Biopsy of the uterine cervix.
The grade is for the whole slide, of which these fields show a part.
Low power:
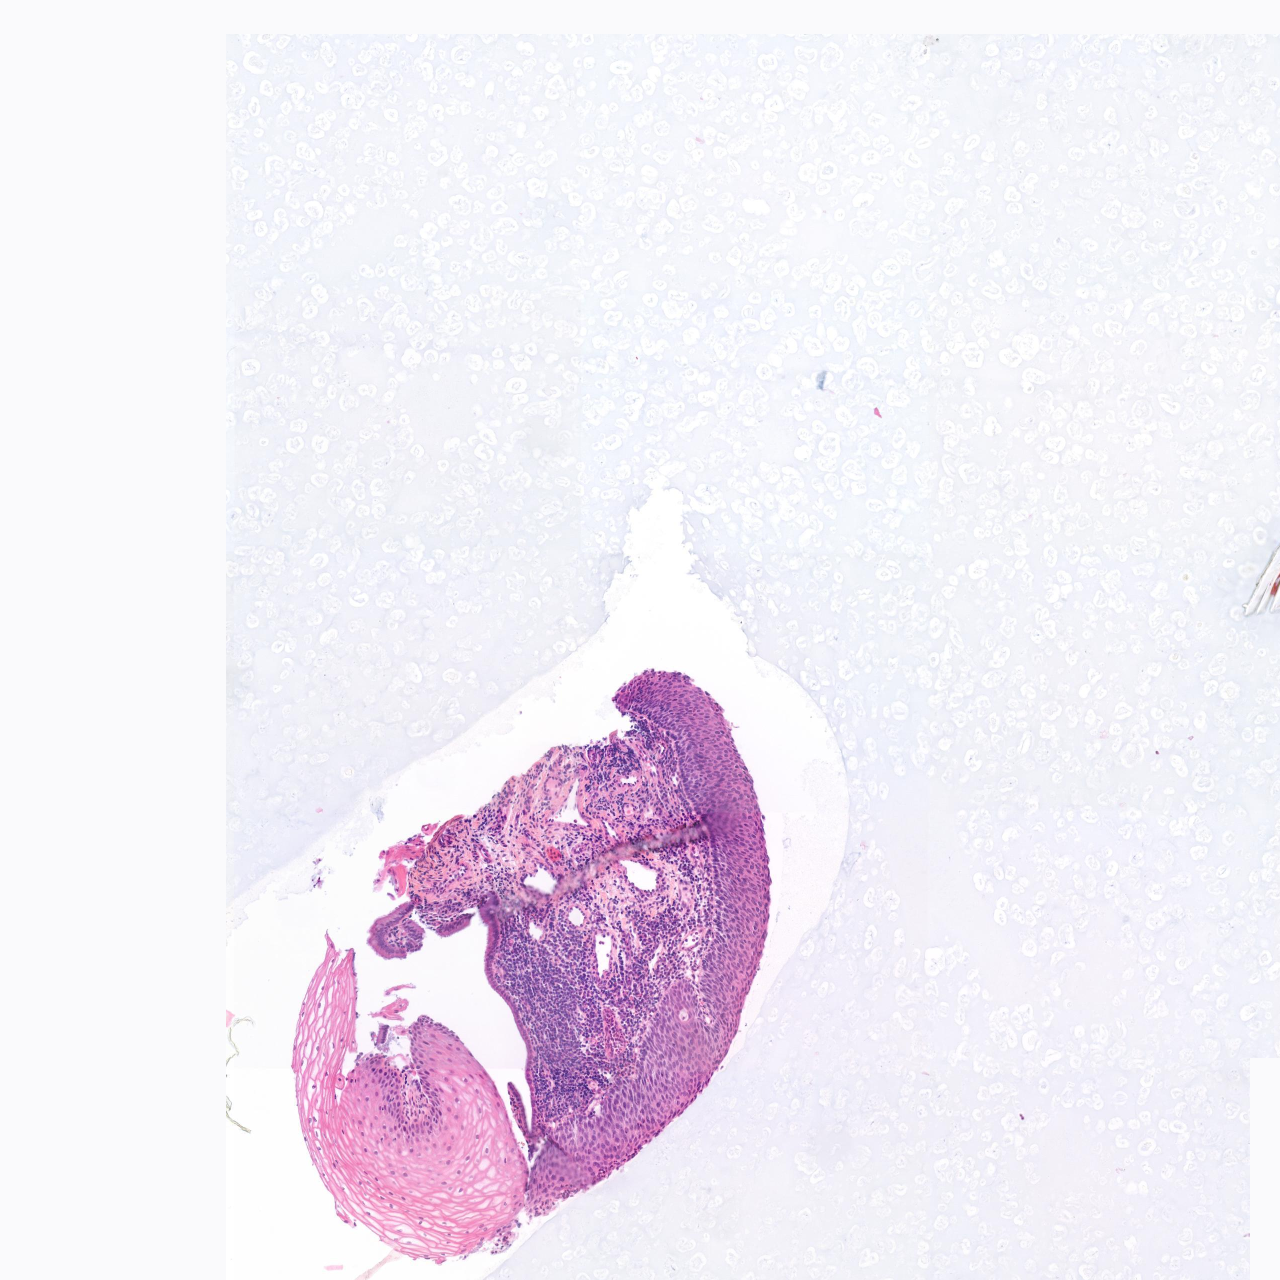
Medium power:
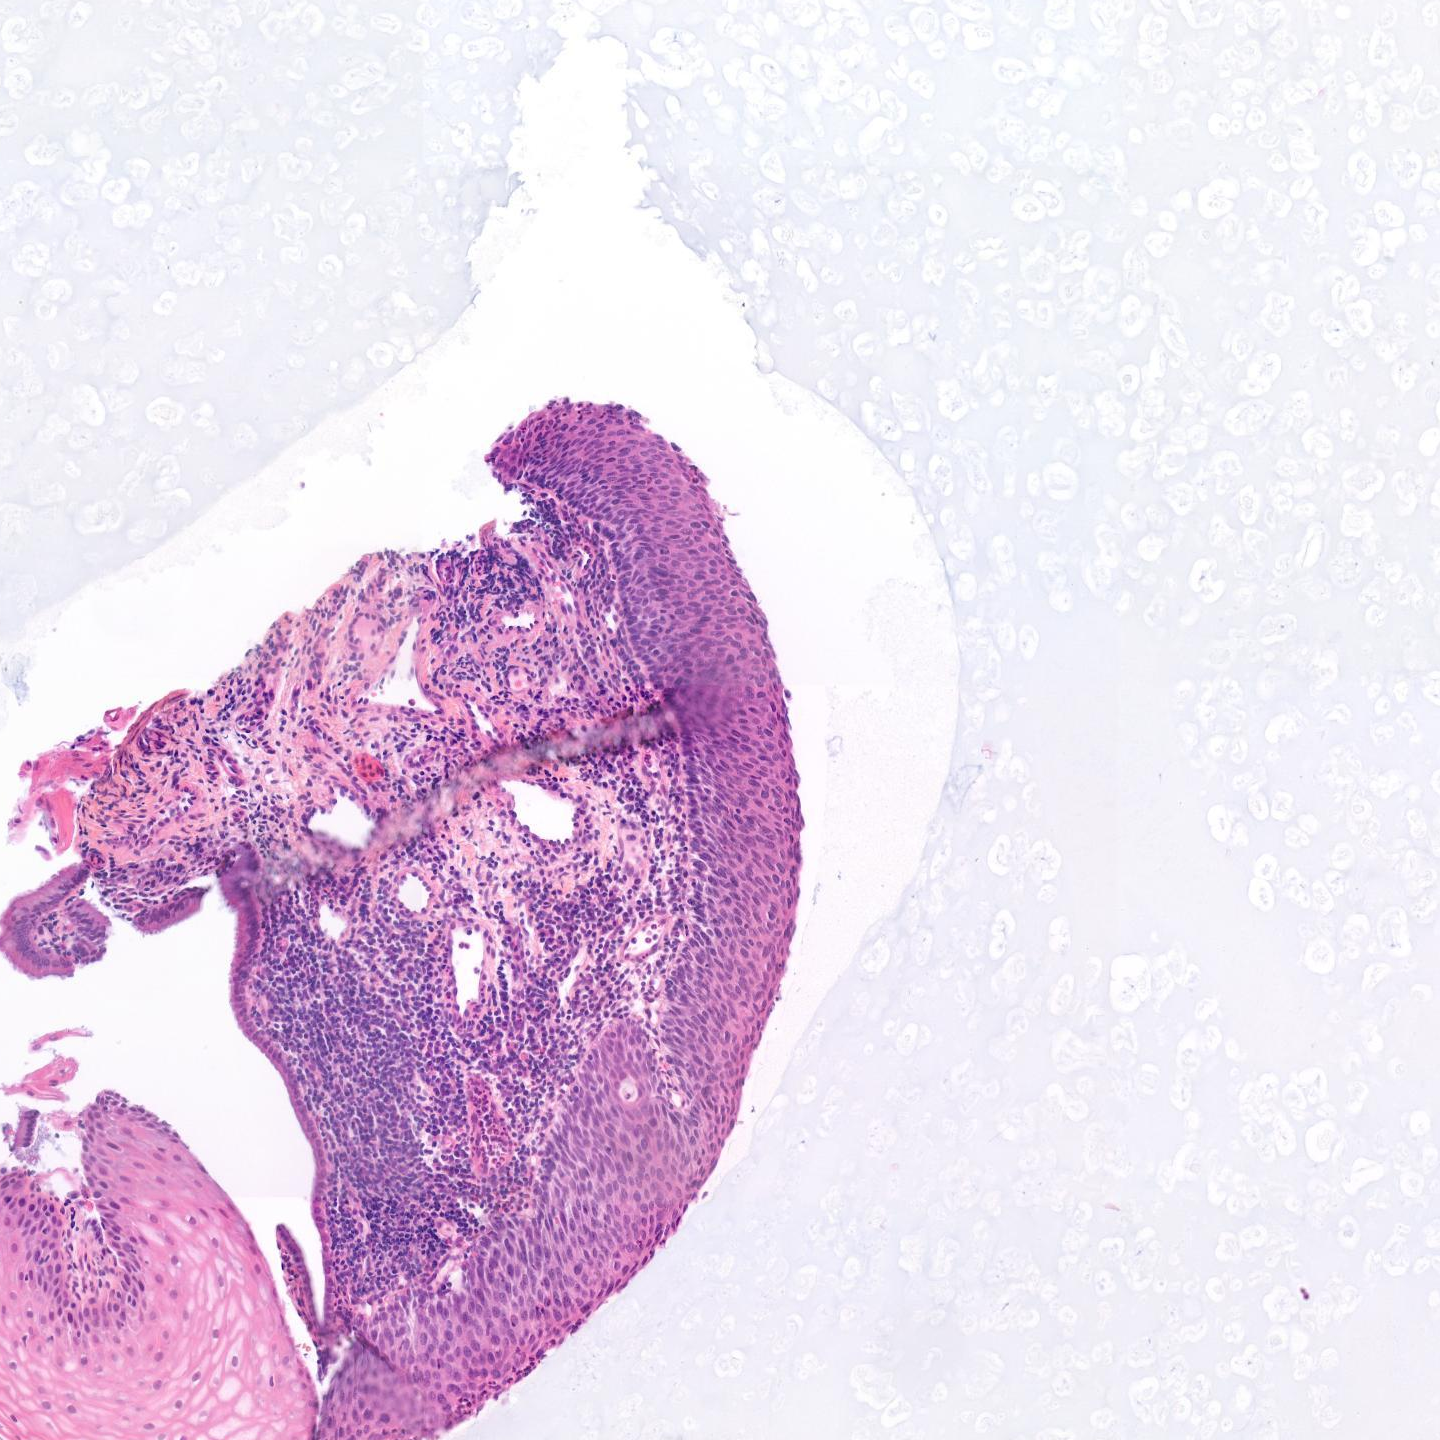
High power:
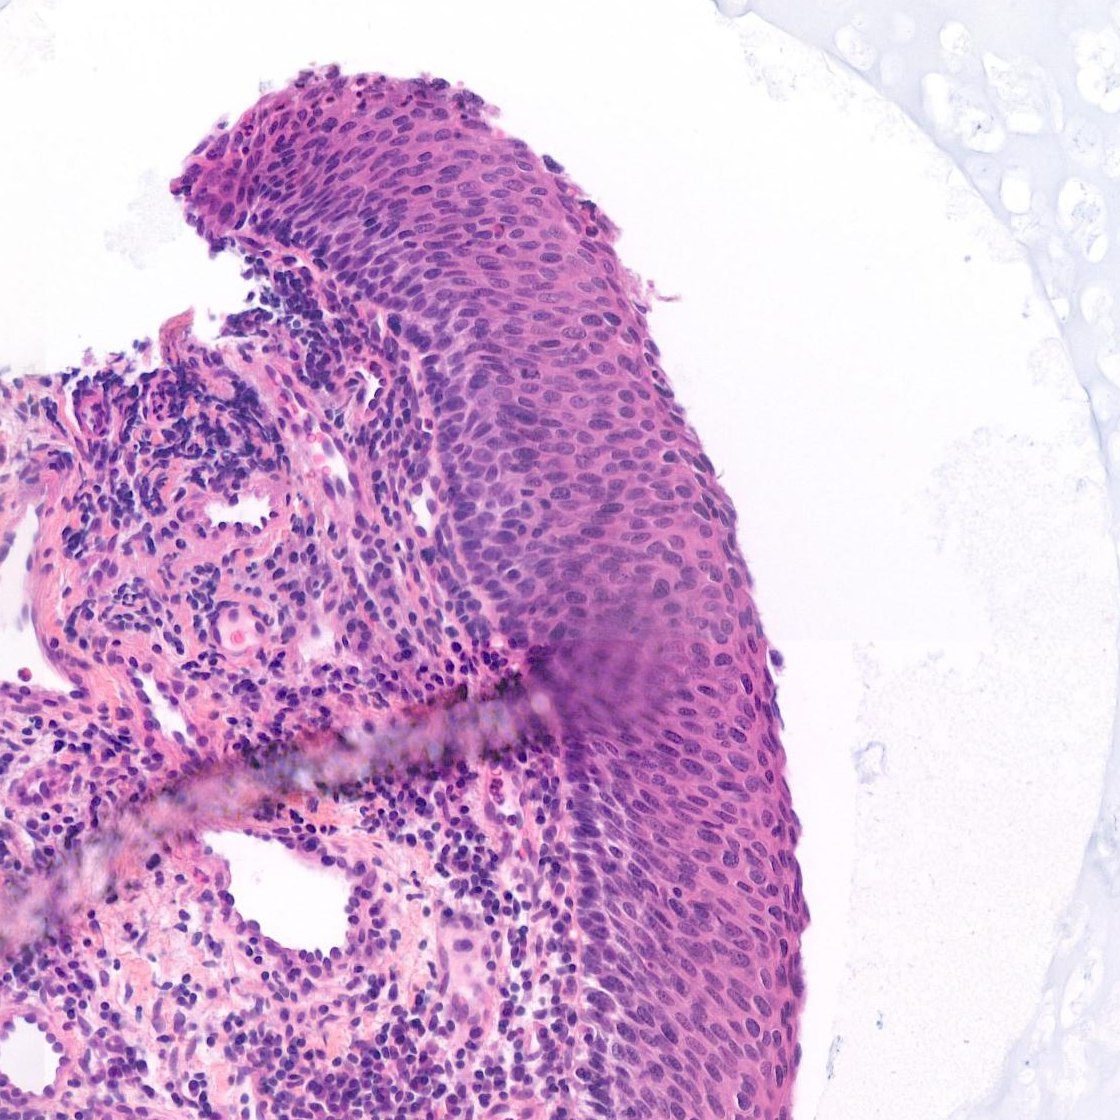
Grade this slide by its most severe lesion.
Slide grade: high-grade squamous intraepithelial lesion.